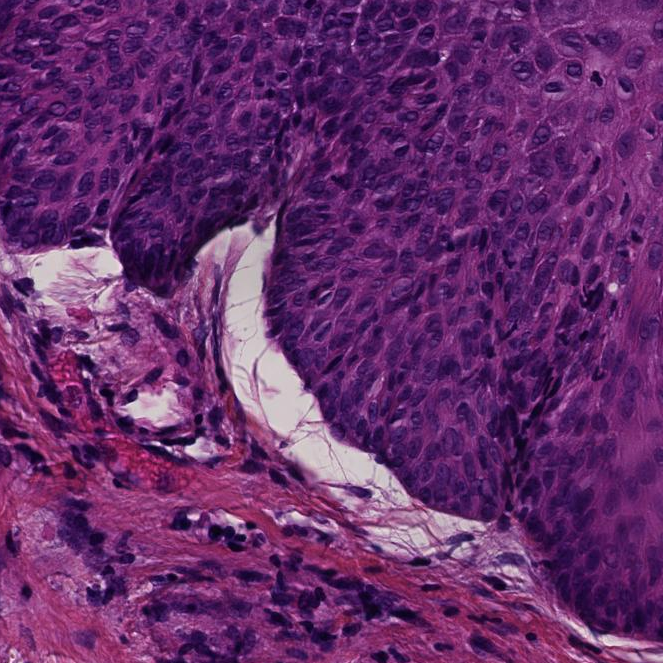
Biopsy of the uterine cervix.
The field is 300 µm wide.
HSIL (high-grade squamous intraepithelial lesion).